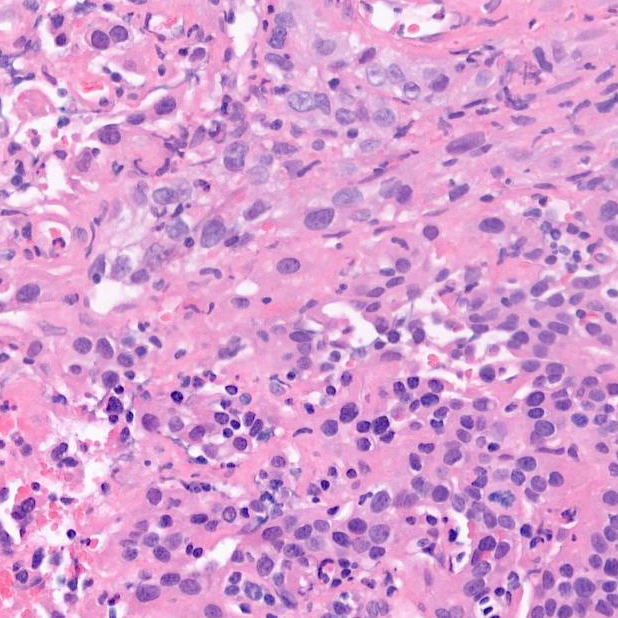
Cervical biopsy.
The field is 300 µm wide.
Invasive cancer (squamous carcinoma).